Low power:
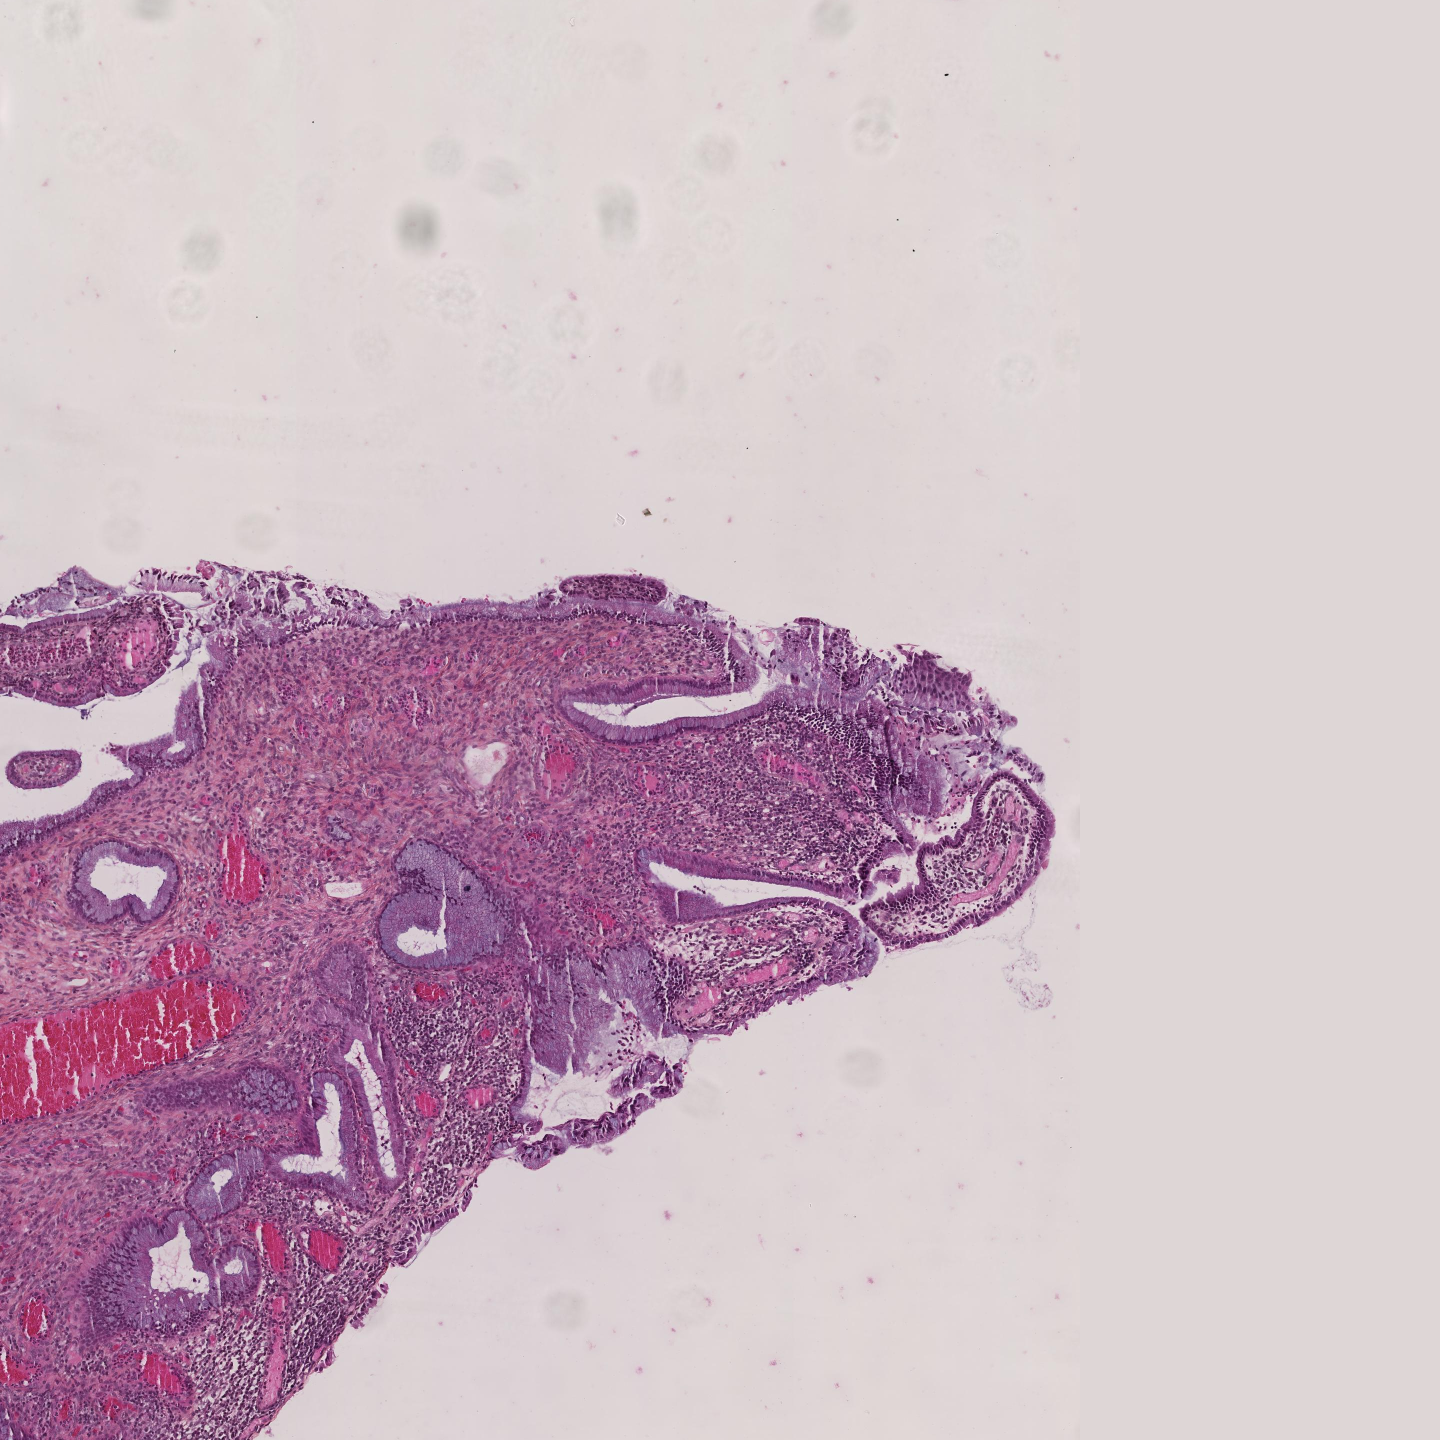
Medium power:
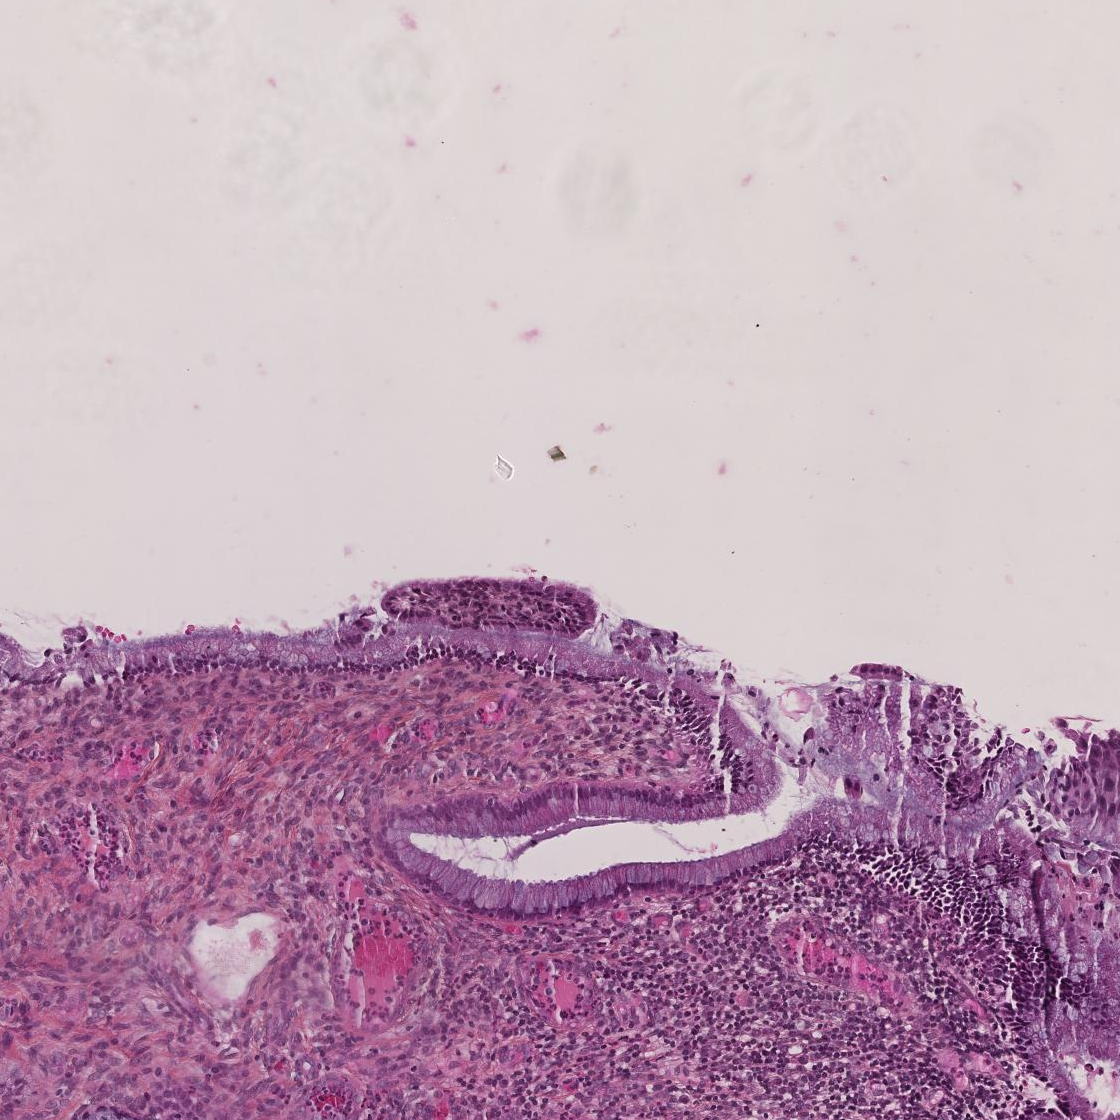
Cervical biopsy.
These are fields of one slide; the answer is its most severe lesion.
Most severe finding on the slide: benign (normal or subnormal).